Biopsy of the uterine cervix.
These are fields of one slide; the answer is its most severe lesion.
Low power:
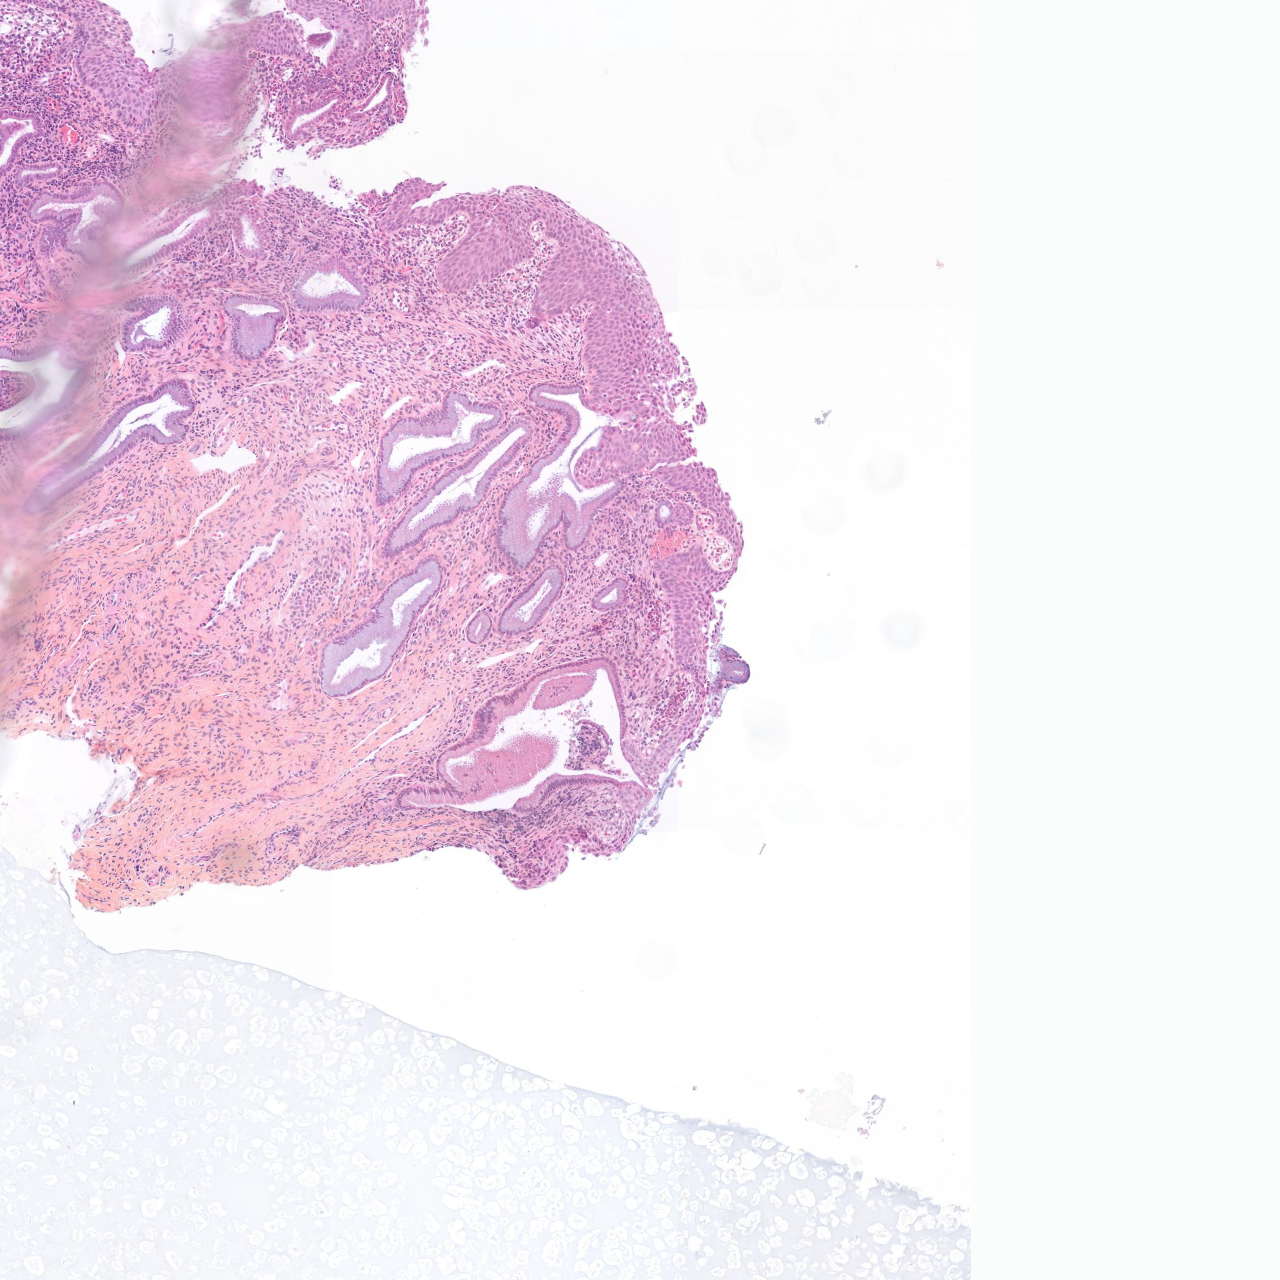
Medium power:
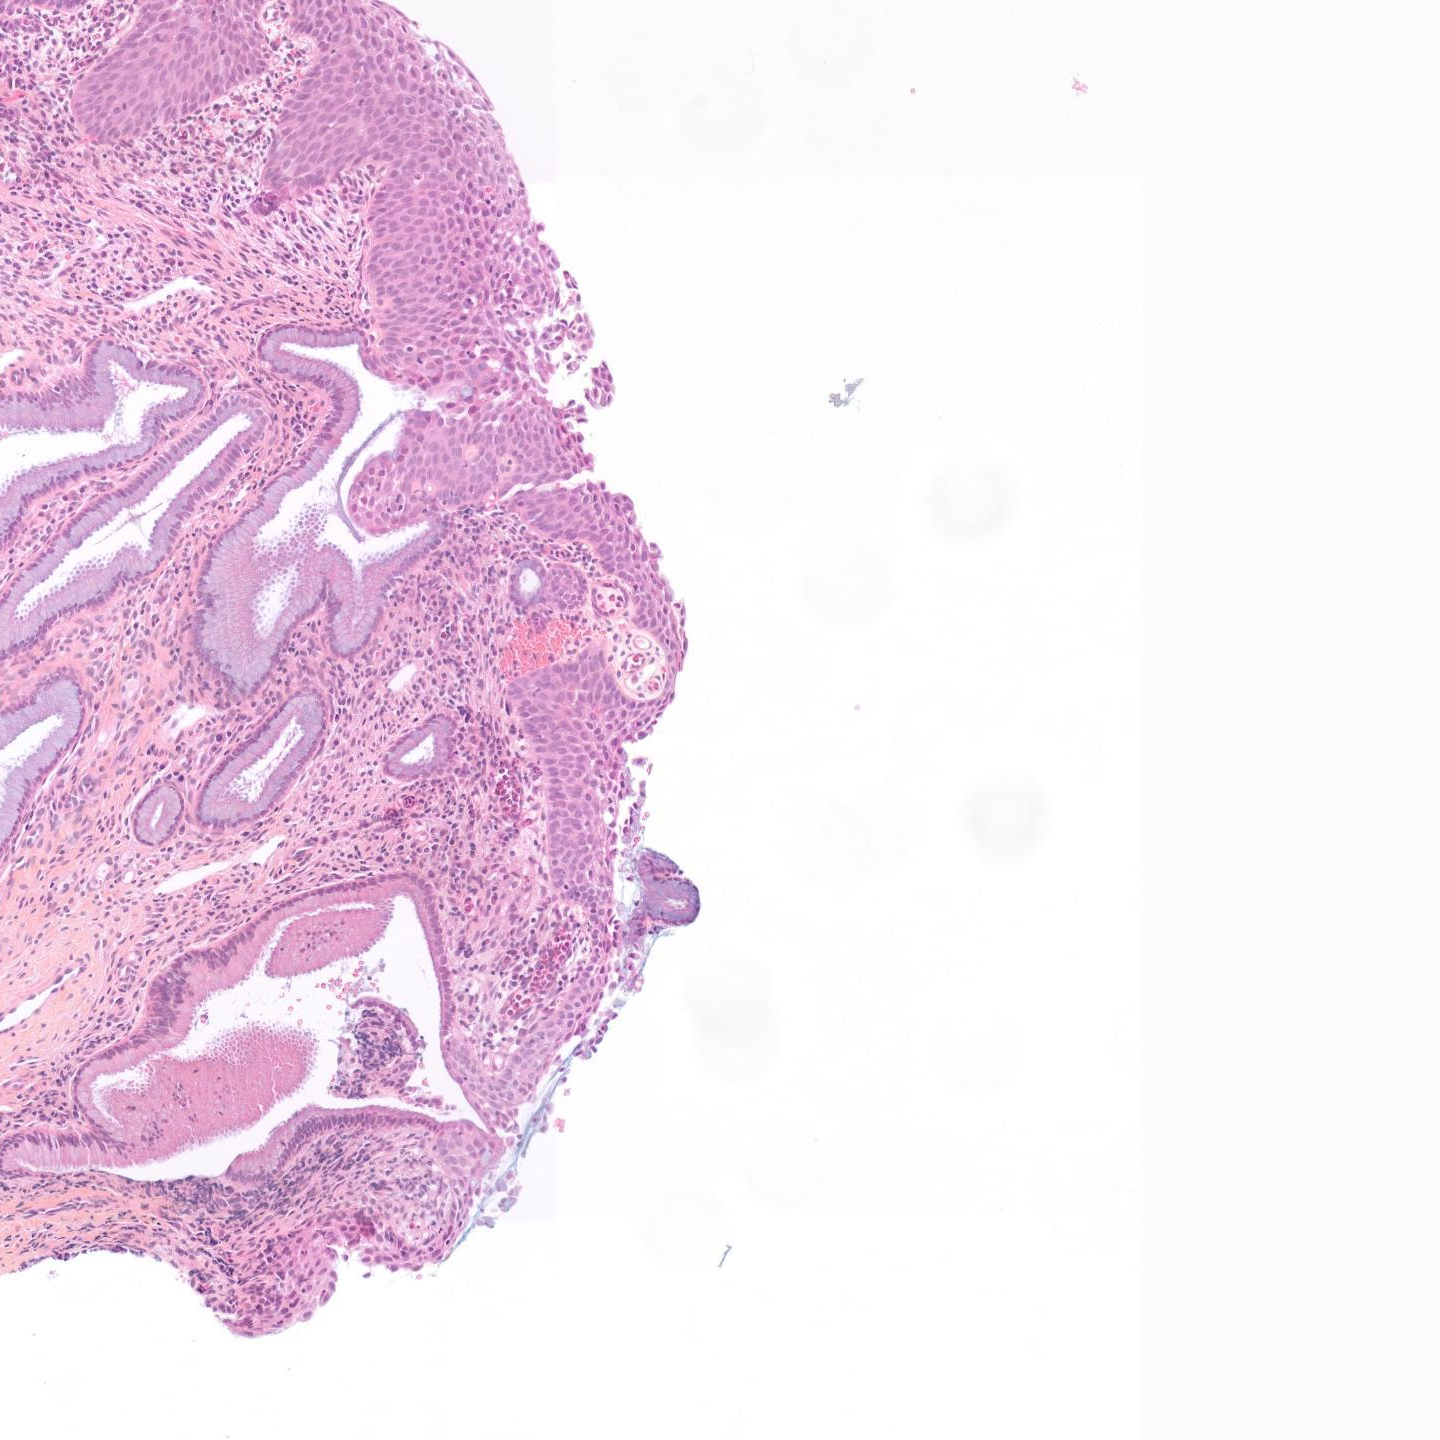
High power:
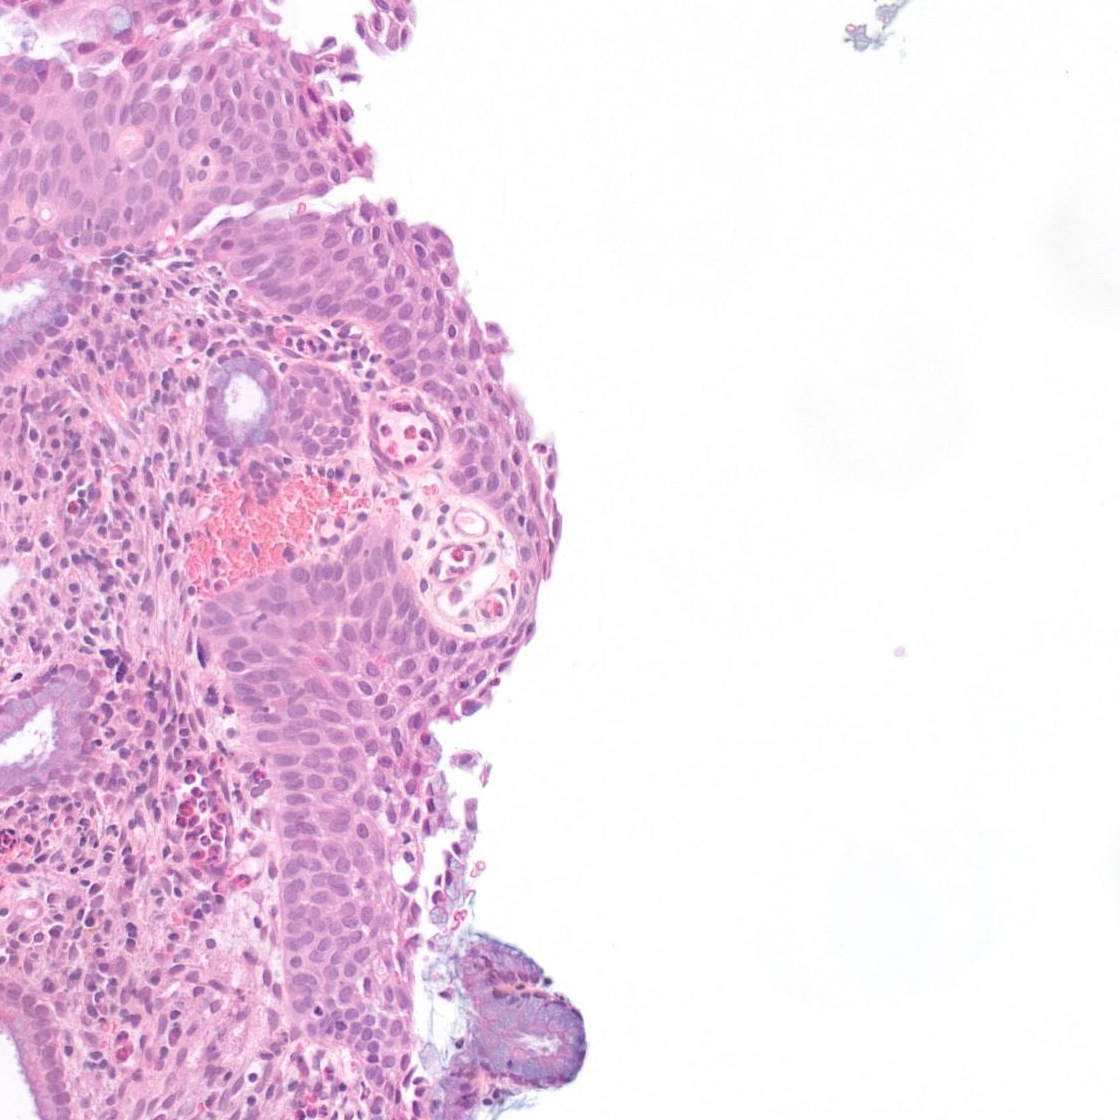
Slide grade: low-grade squamous intraepithelial lesion.